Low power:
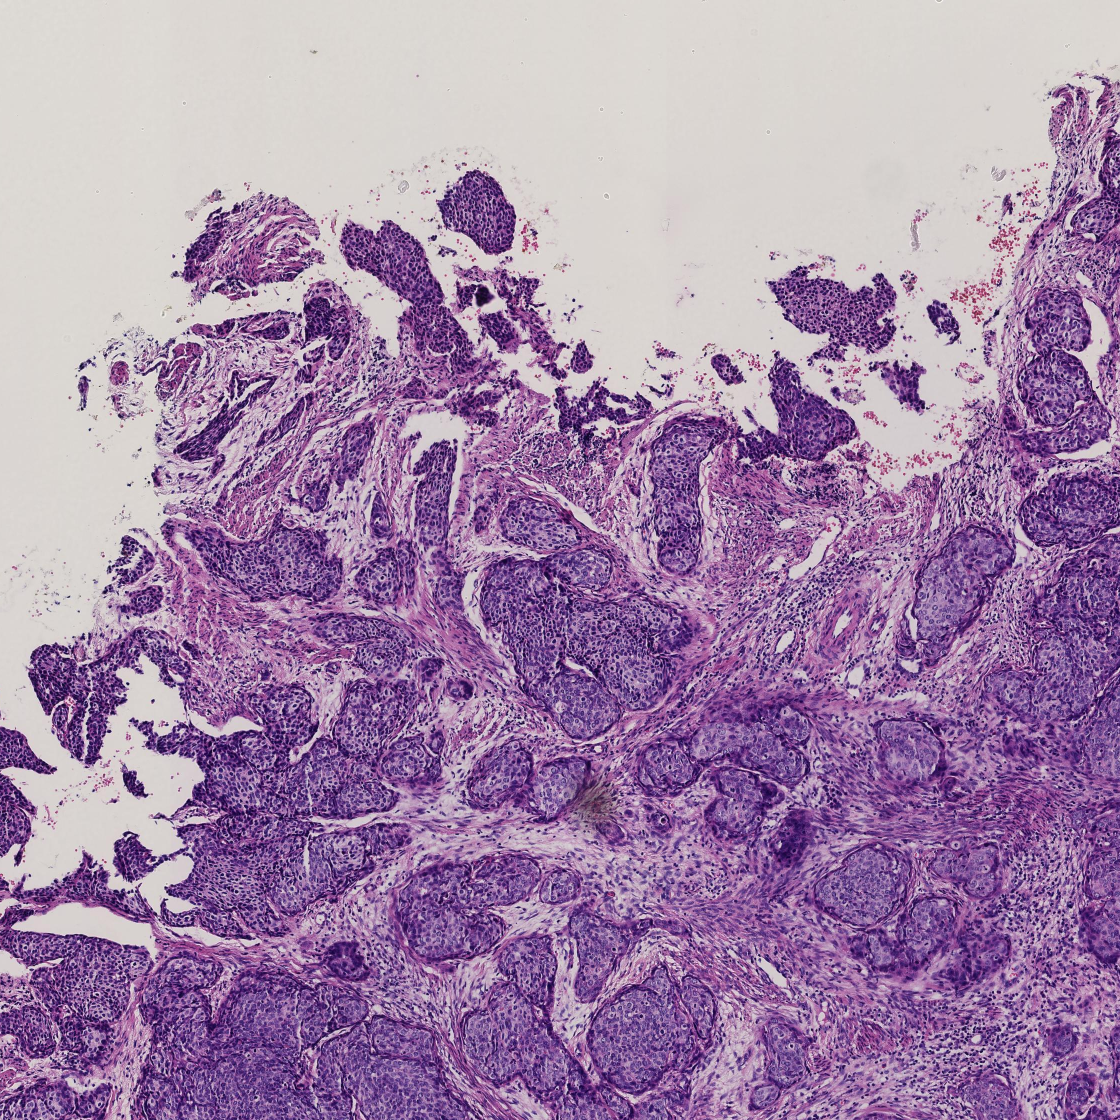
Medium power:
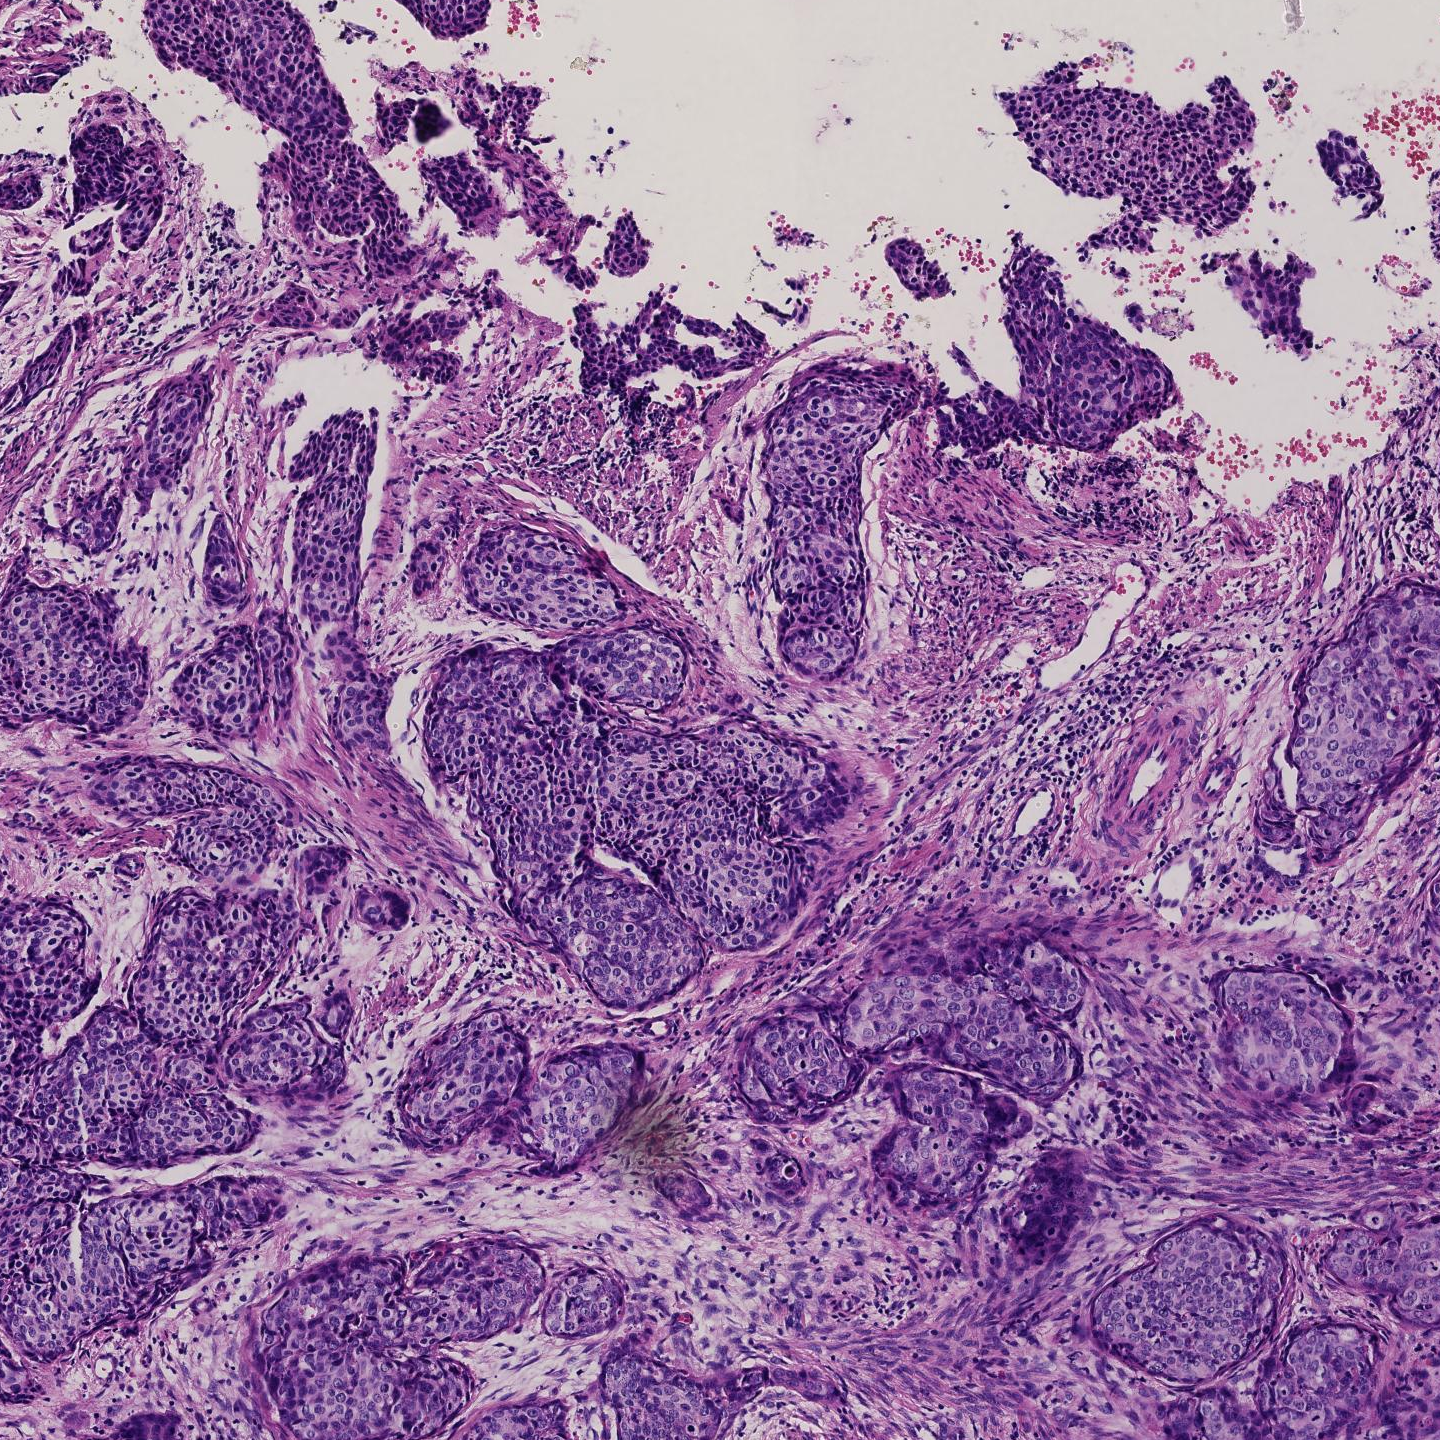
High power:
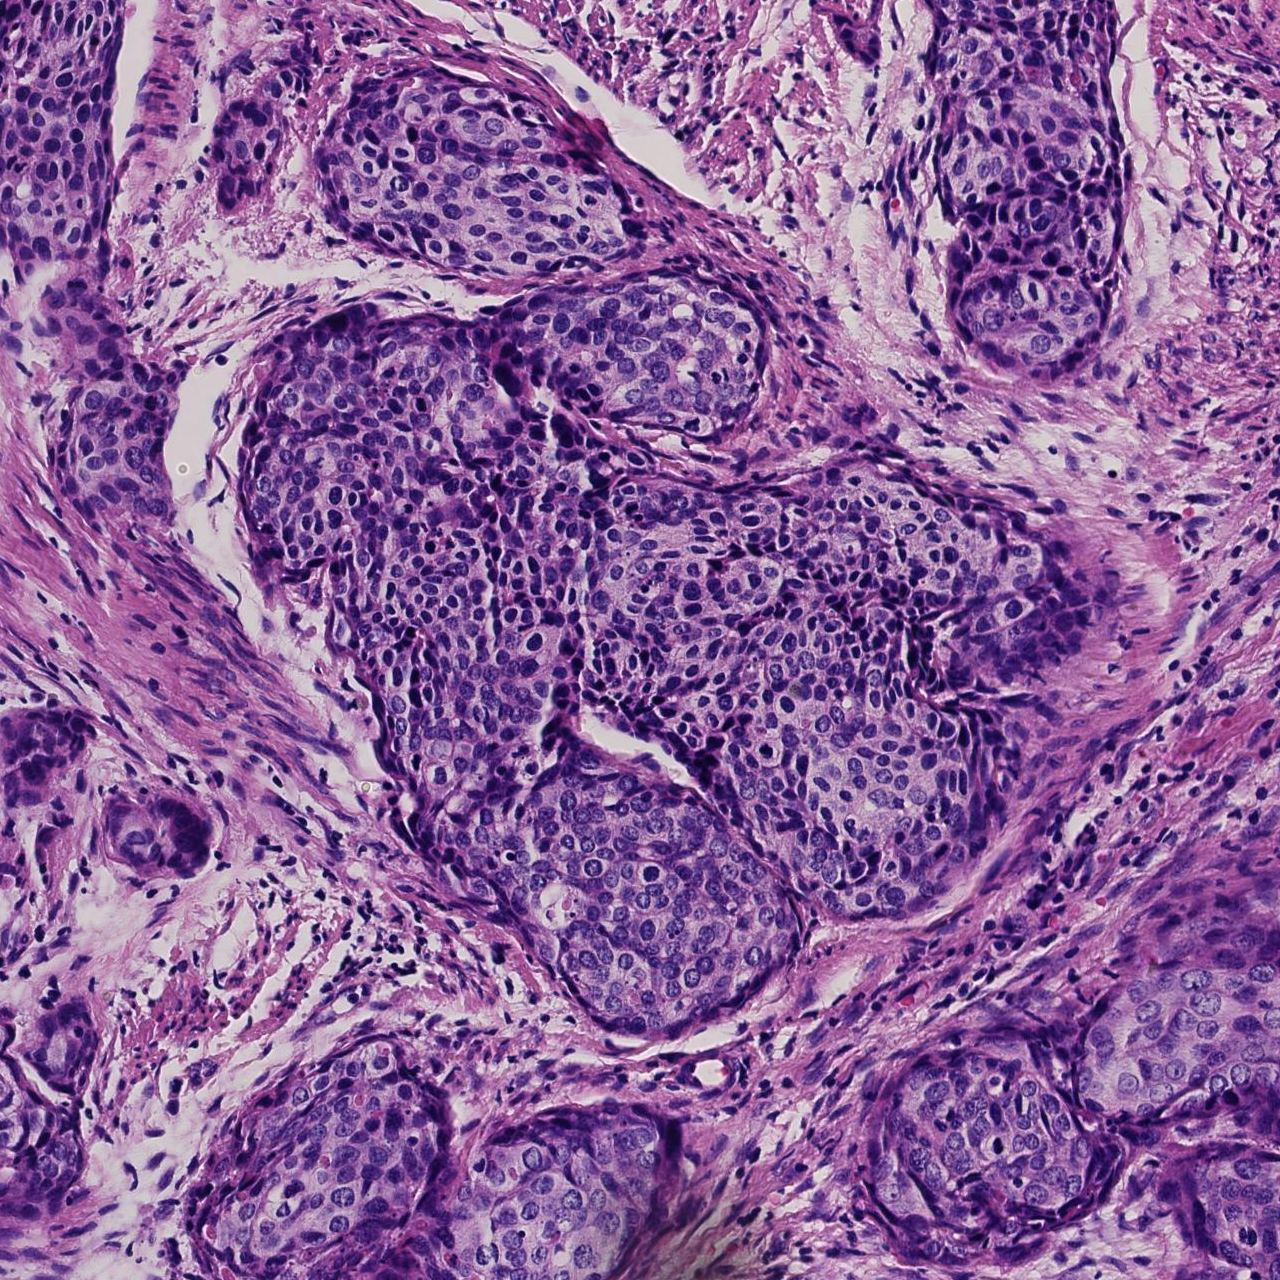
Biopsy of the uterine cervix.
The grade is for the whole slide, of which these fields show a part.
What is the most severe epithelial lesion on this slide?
Slide grade: invasive squamous carcinoma.